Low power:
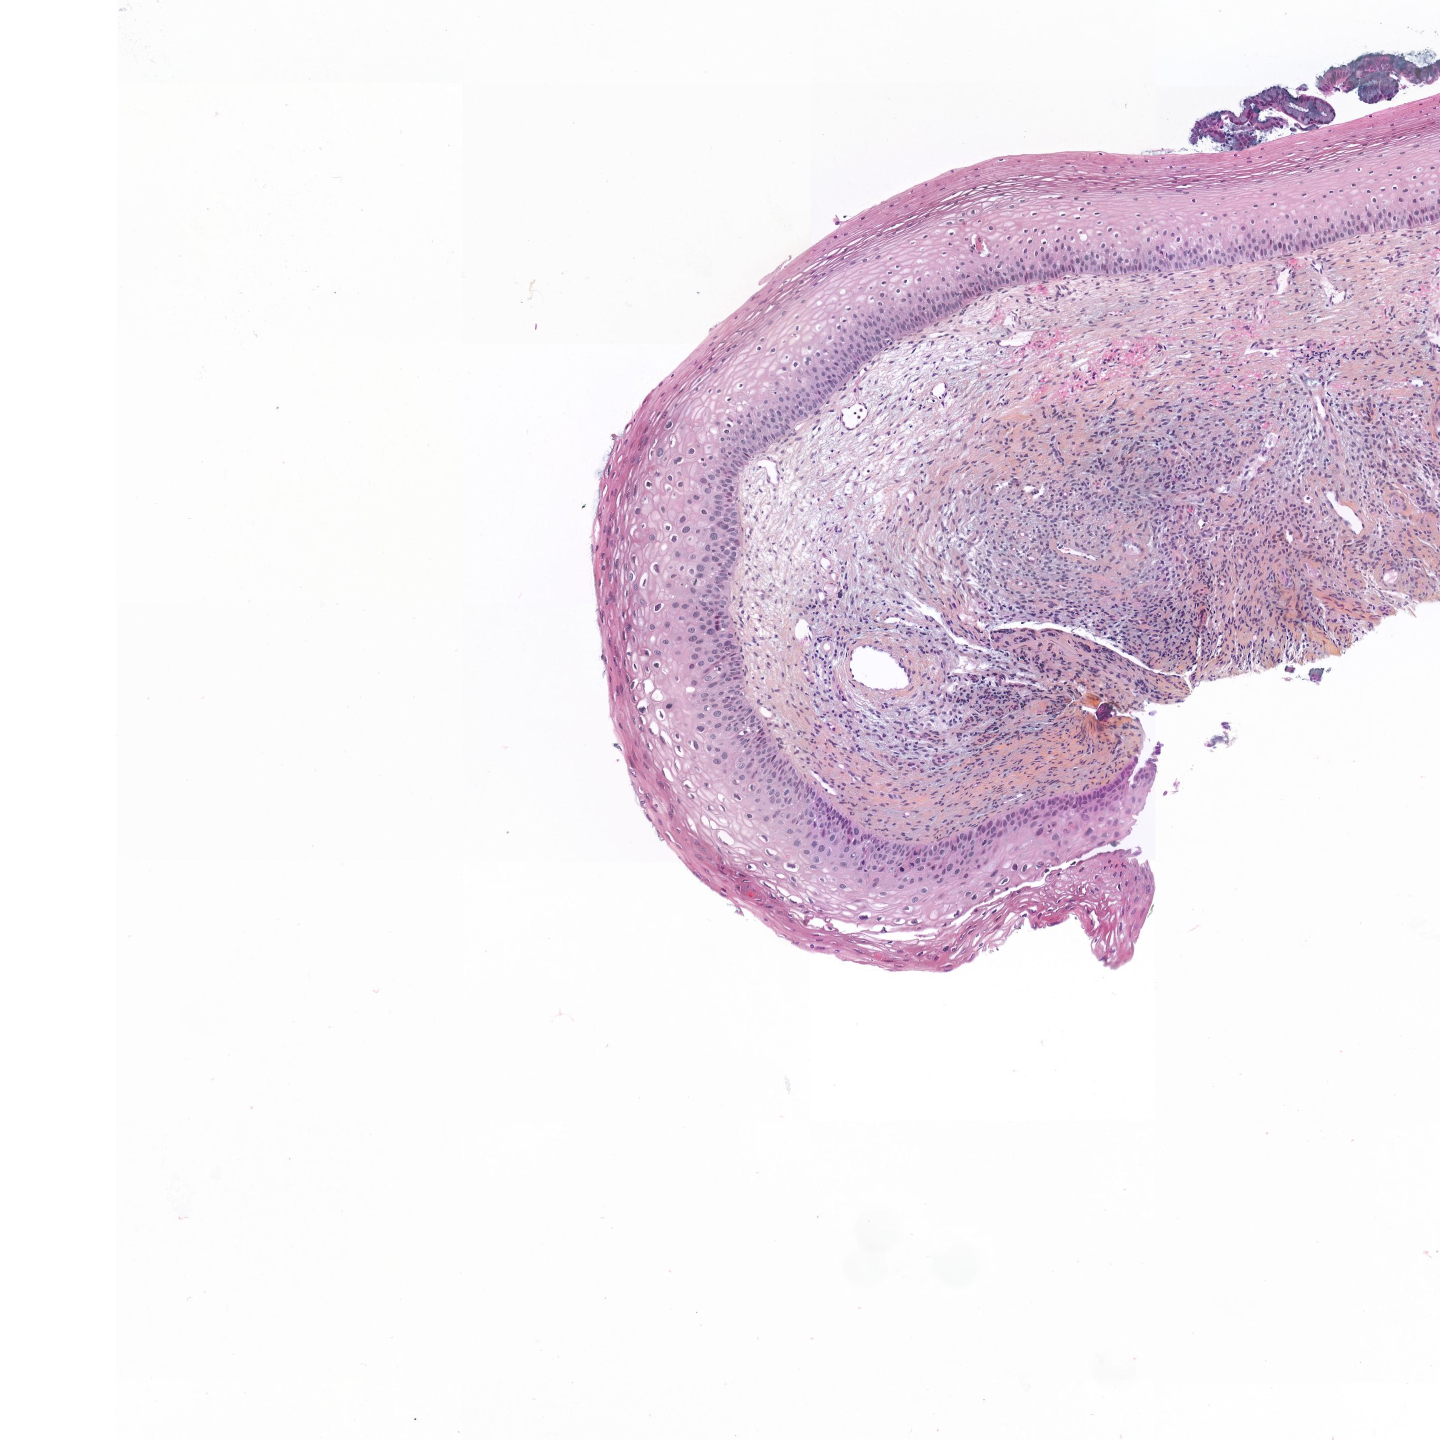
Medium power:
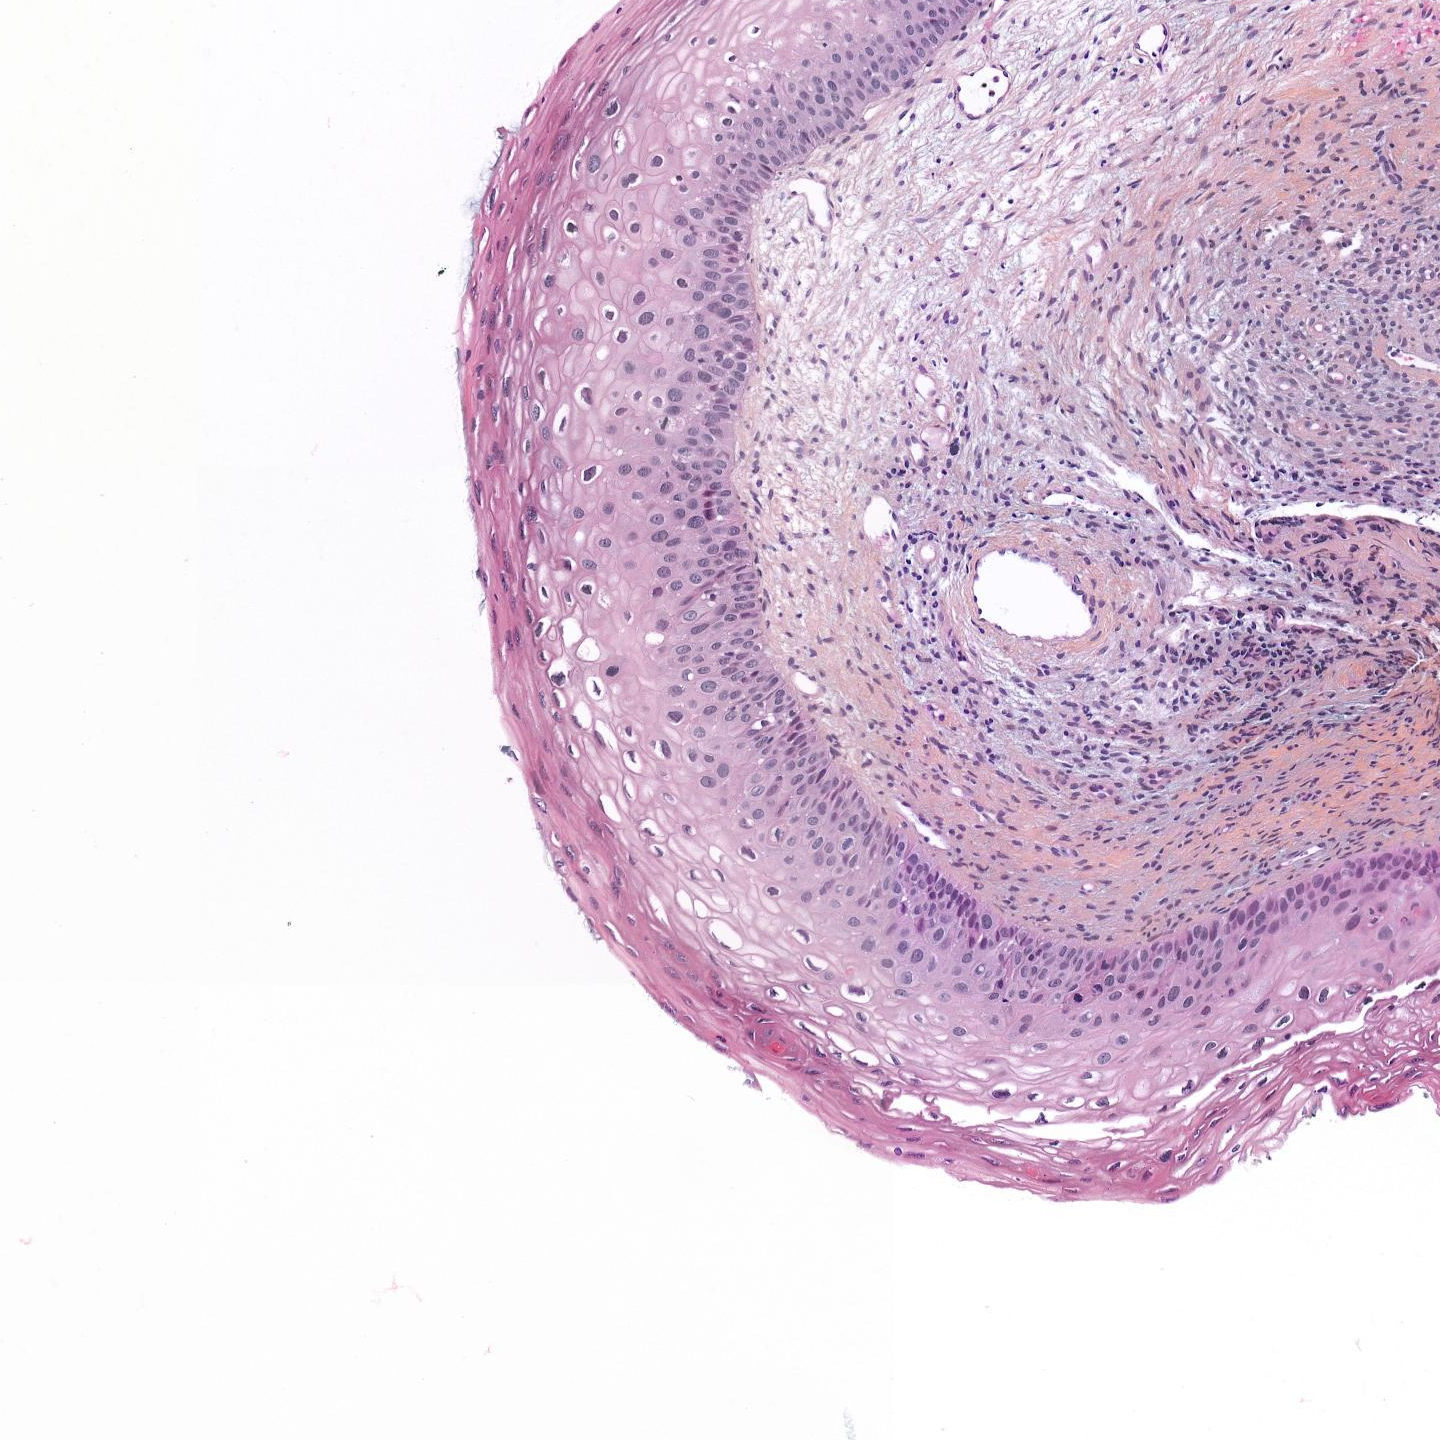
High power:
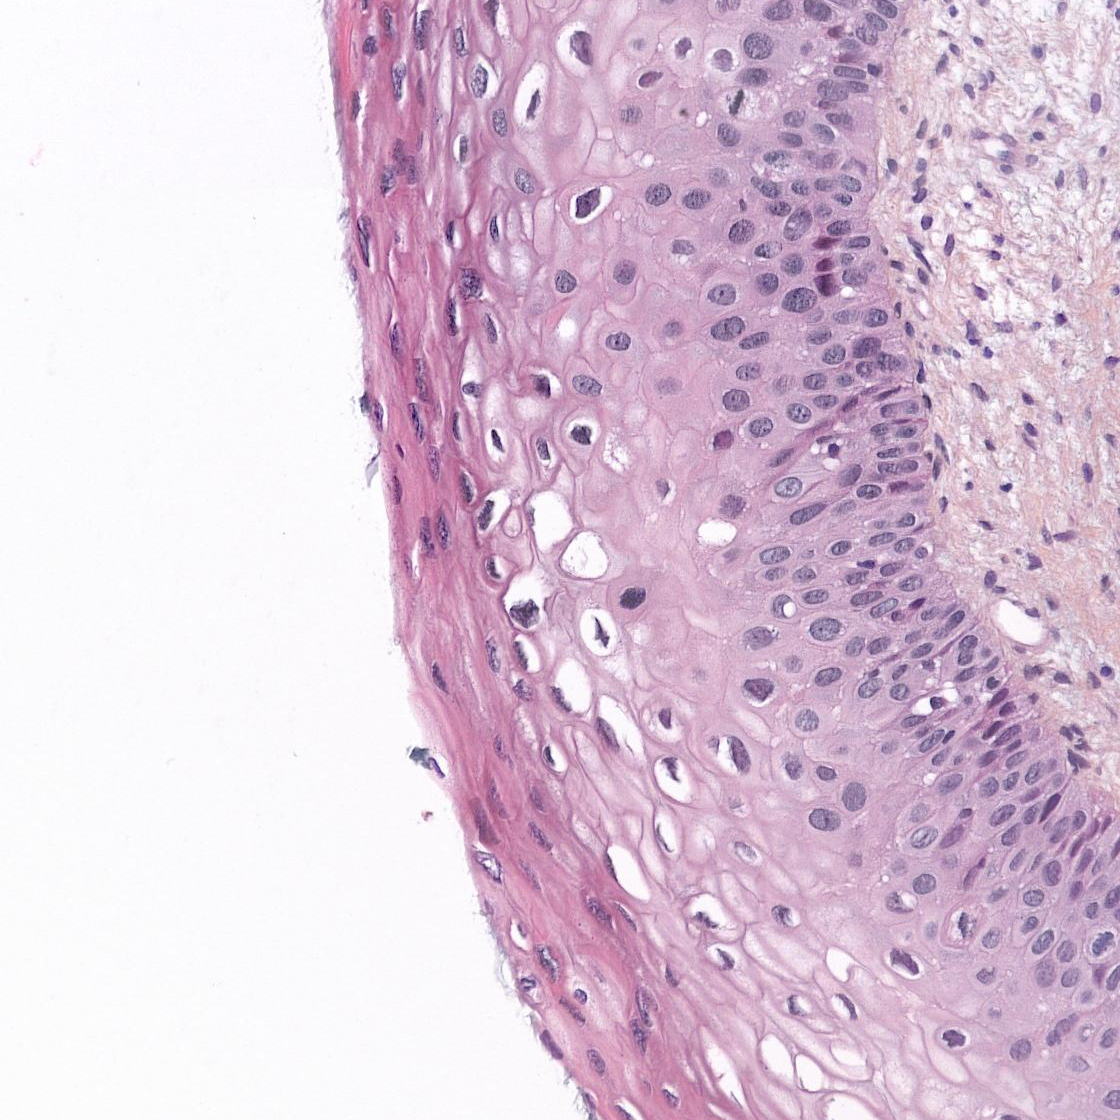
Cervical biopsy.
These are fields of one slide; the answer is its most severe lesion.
Slide grade: low-grade squamous intraepithelial lesion.